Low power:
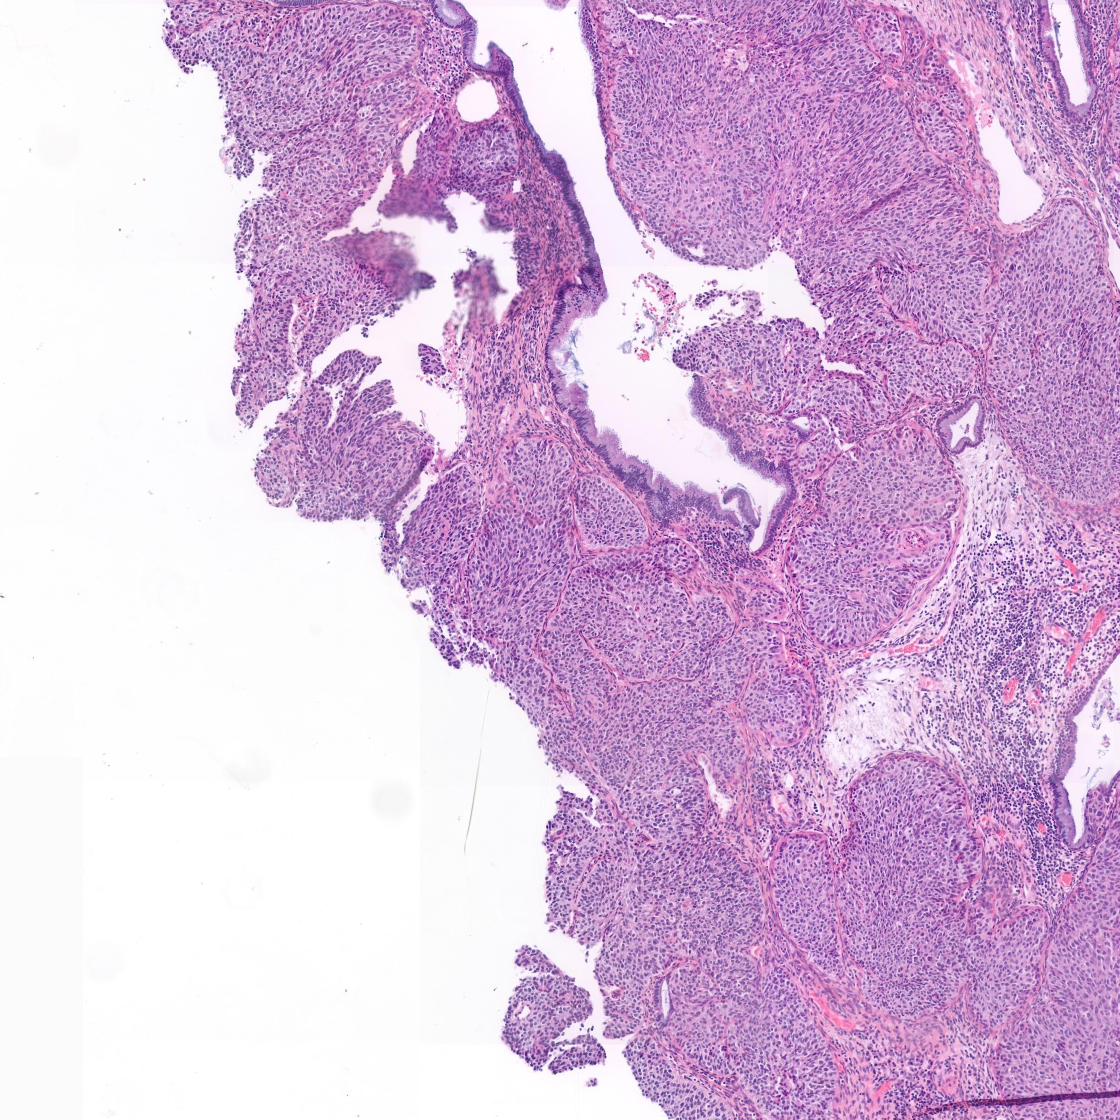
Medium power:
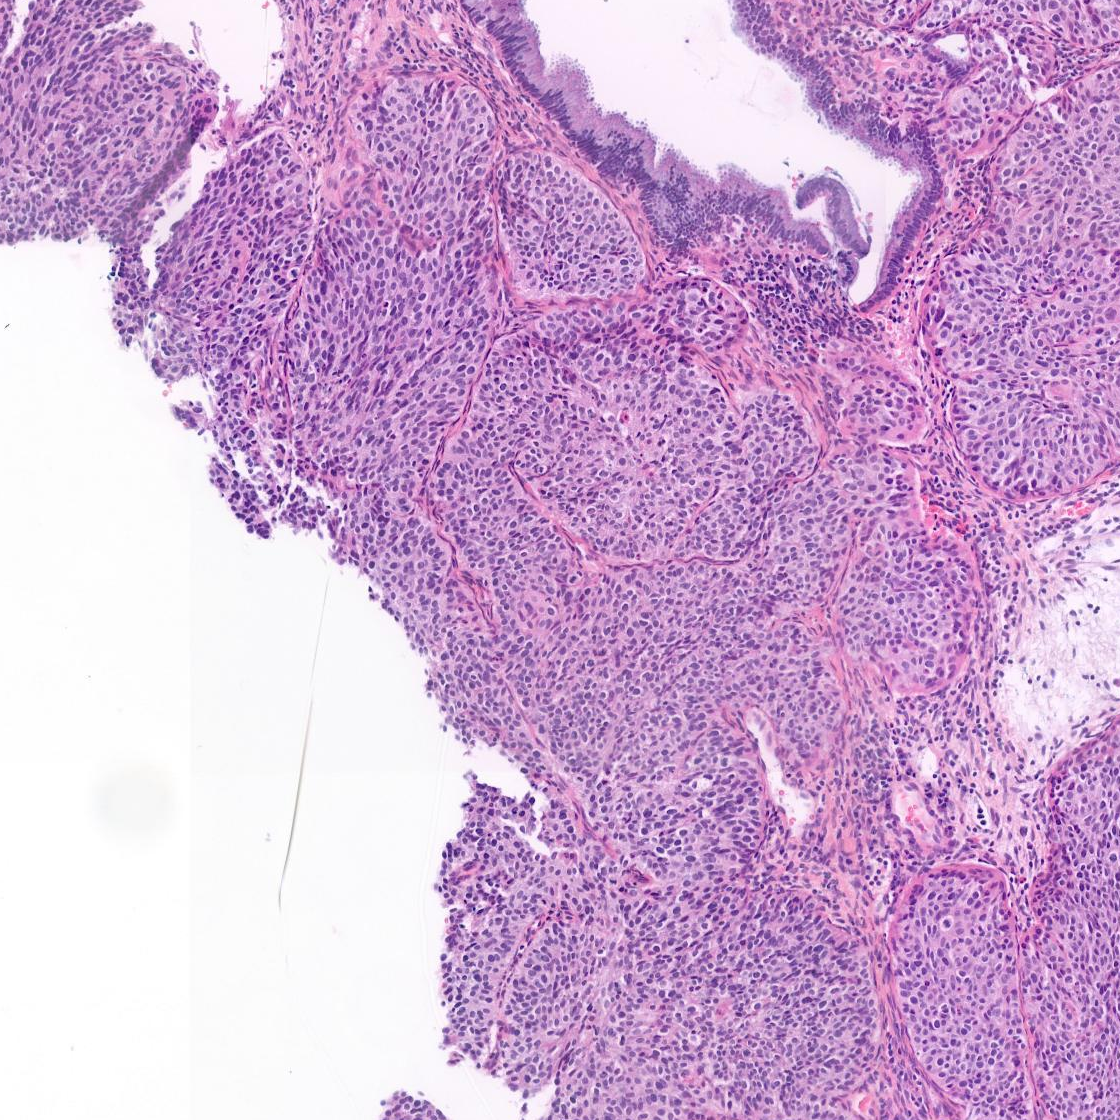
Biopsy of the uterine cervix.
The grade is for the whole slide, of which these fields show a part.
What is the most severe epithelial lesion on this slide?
Invasive cancer (squamous carcinoma).